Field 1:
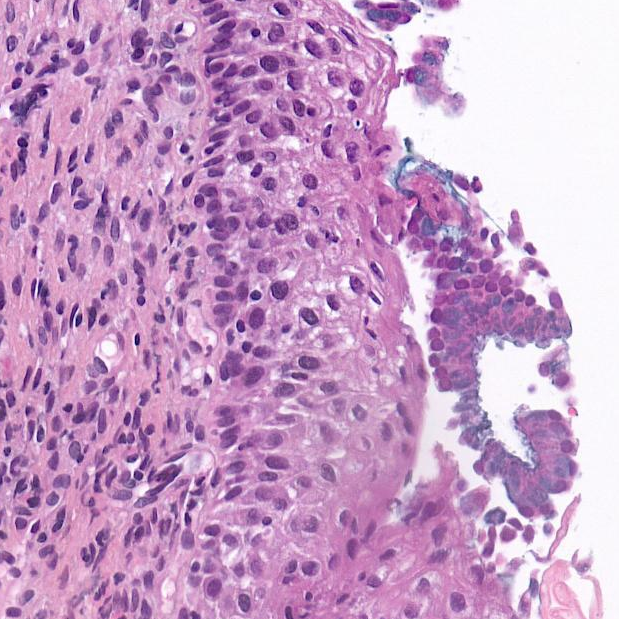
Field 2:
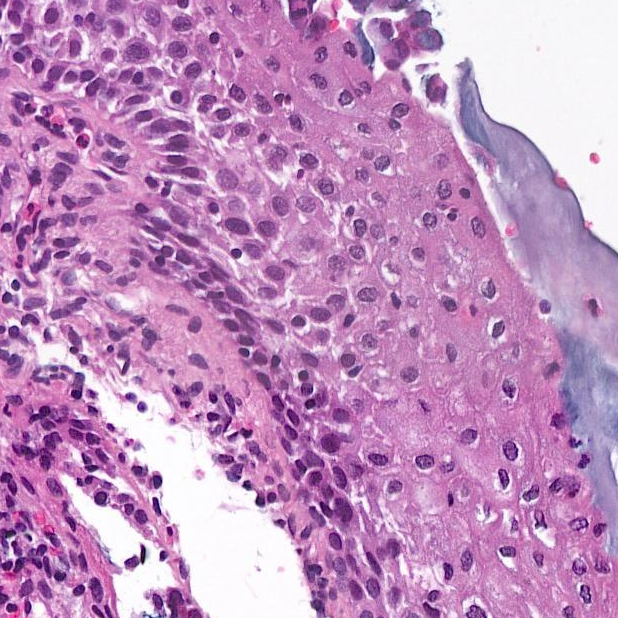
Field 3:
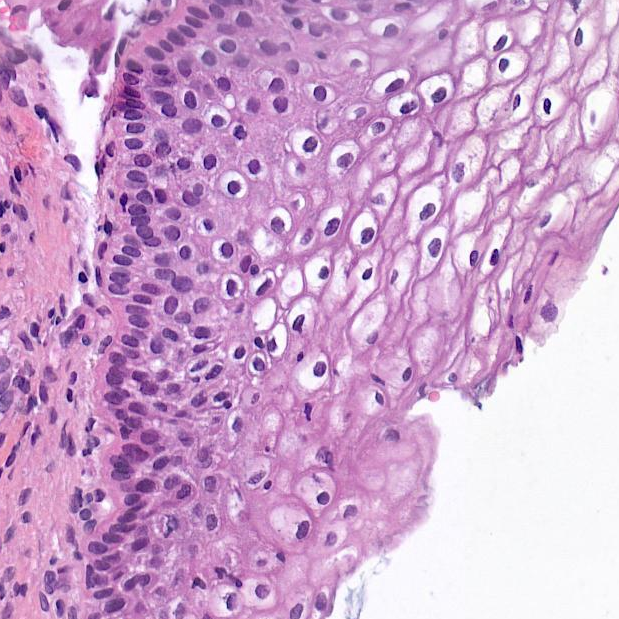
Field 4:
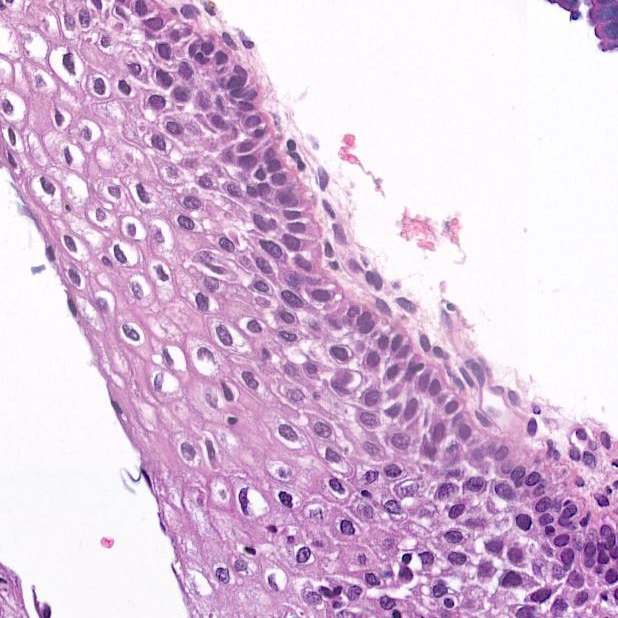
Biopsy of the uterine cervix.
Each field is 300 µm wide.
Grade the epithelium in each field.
Field 1: benign.
Field 2: benign.
Field 3: benign.
Field 4: benign.